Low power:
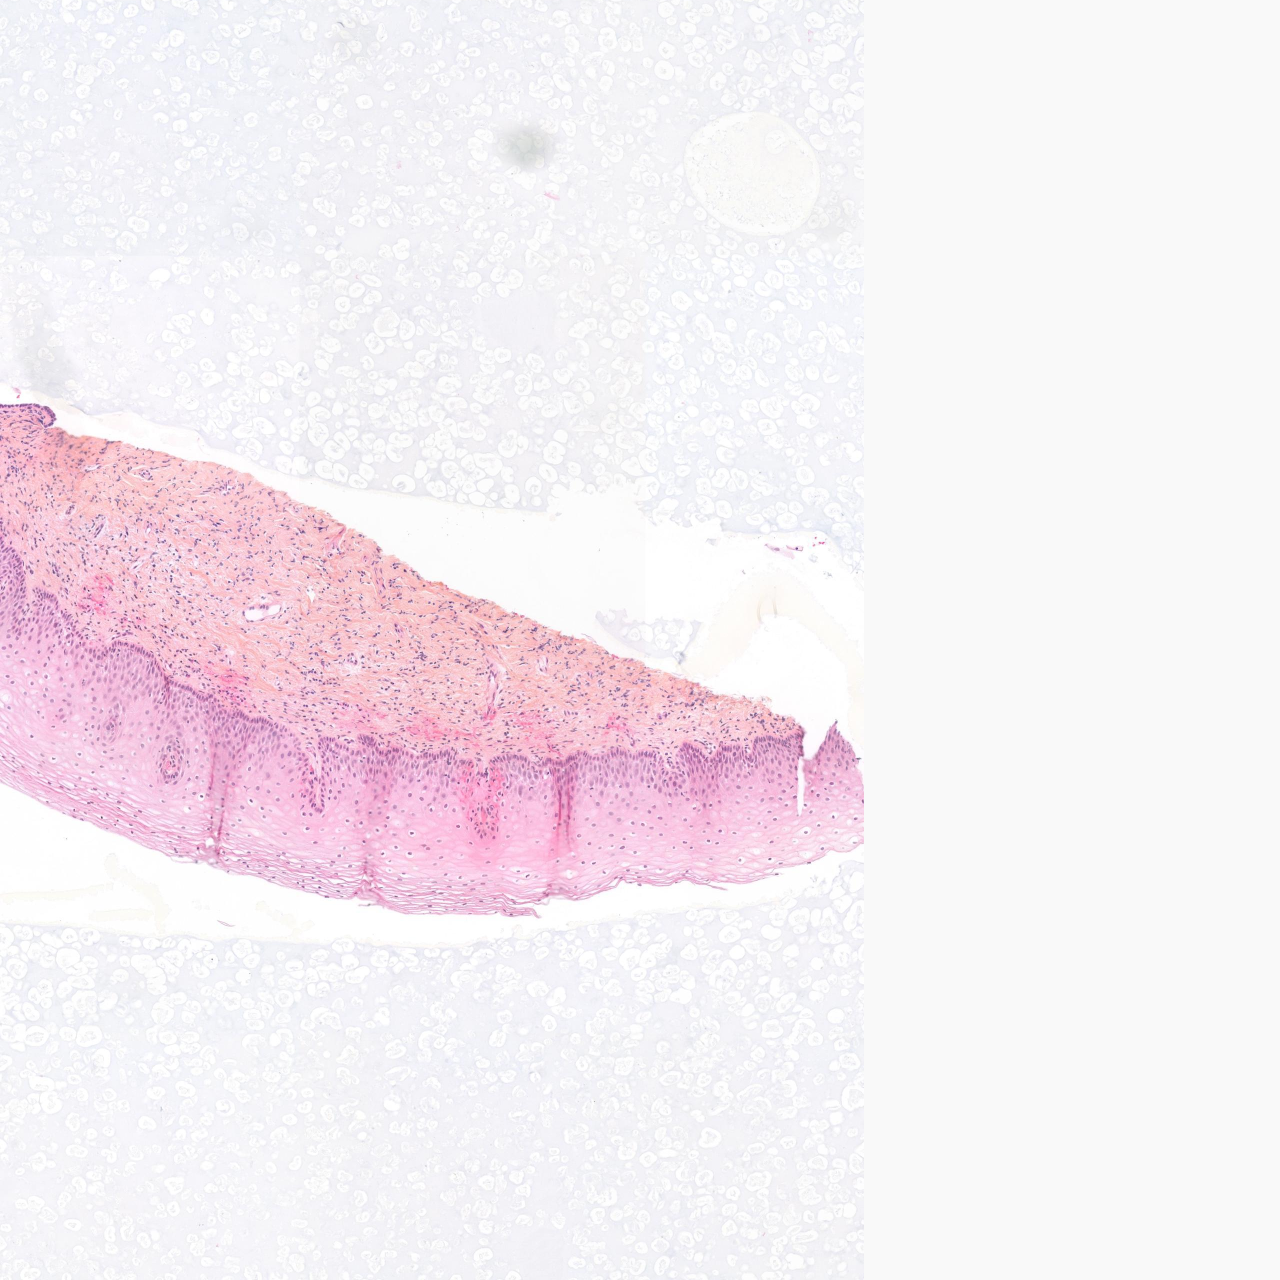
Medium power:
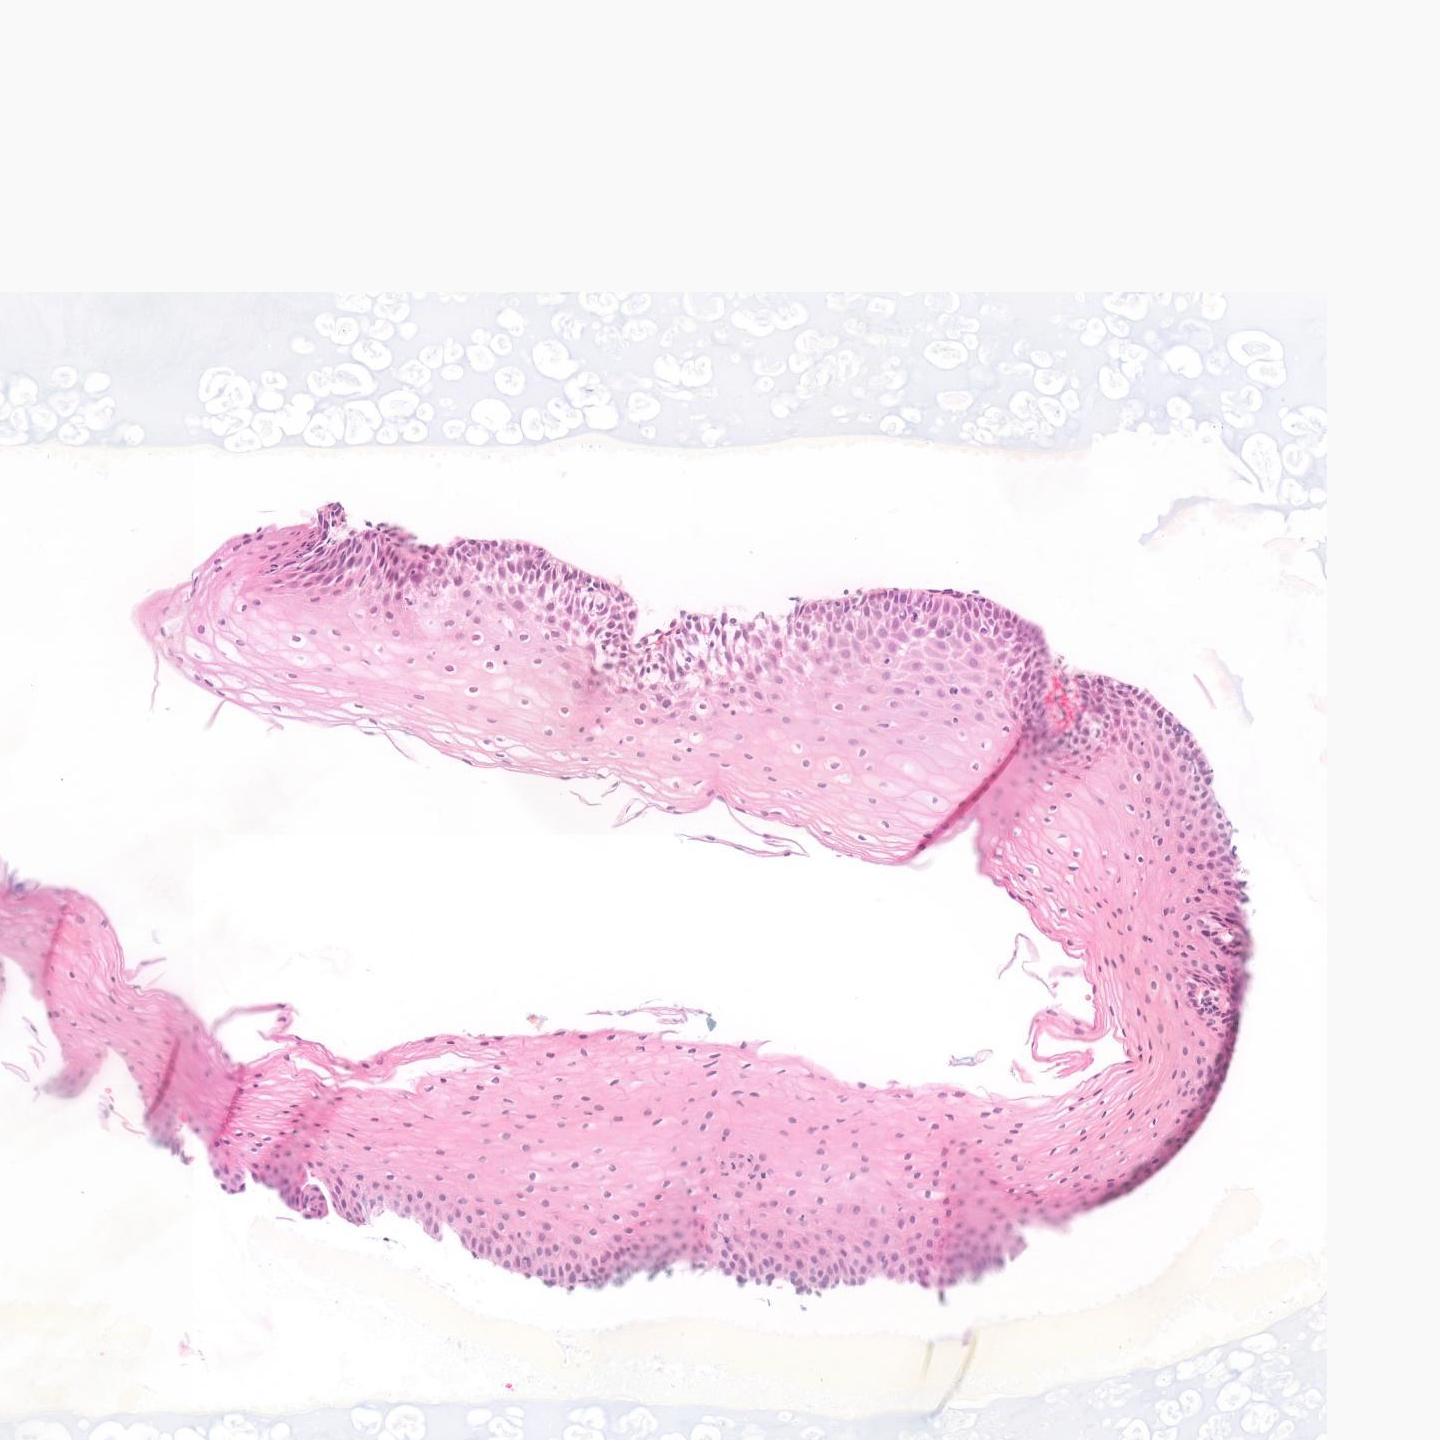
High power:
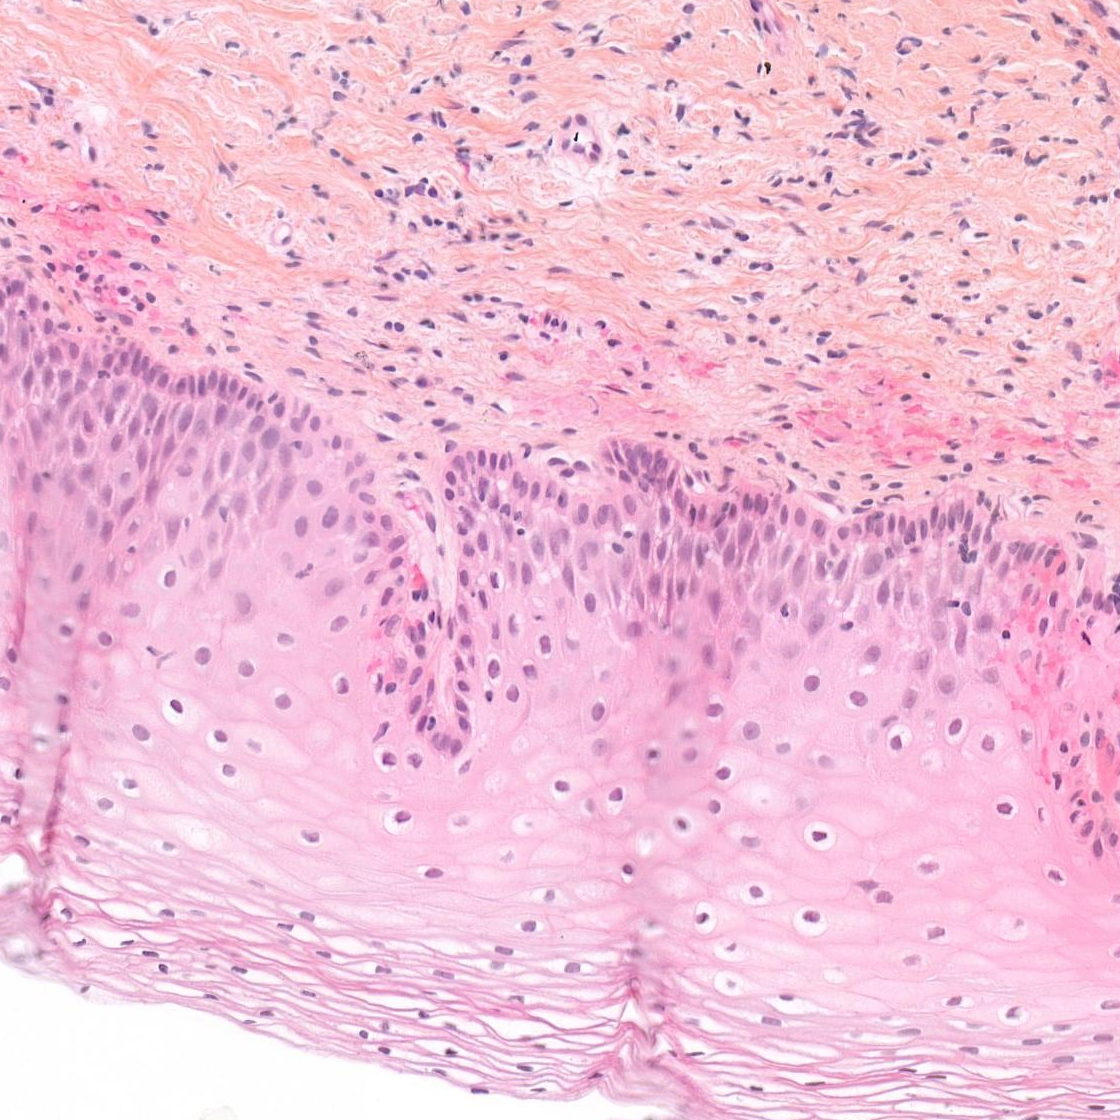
Cervical biopsy.
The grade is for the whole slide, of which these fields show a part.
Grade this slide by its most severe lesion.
Most severe finding on the slide: benign.